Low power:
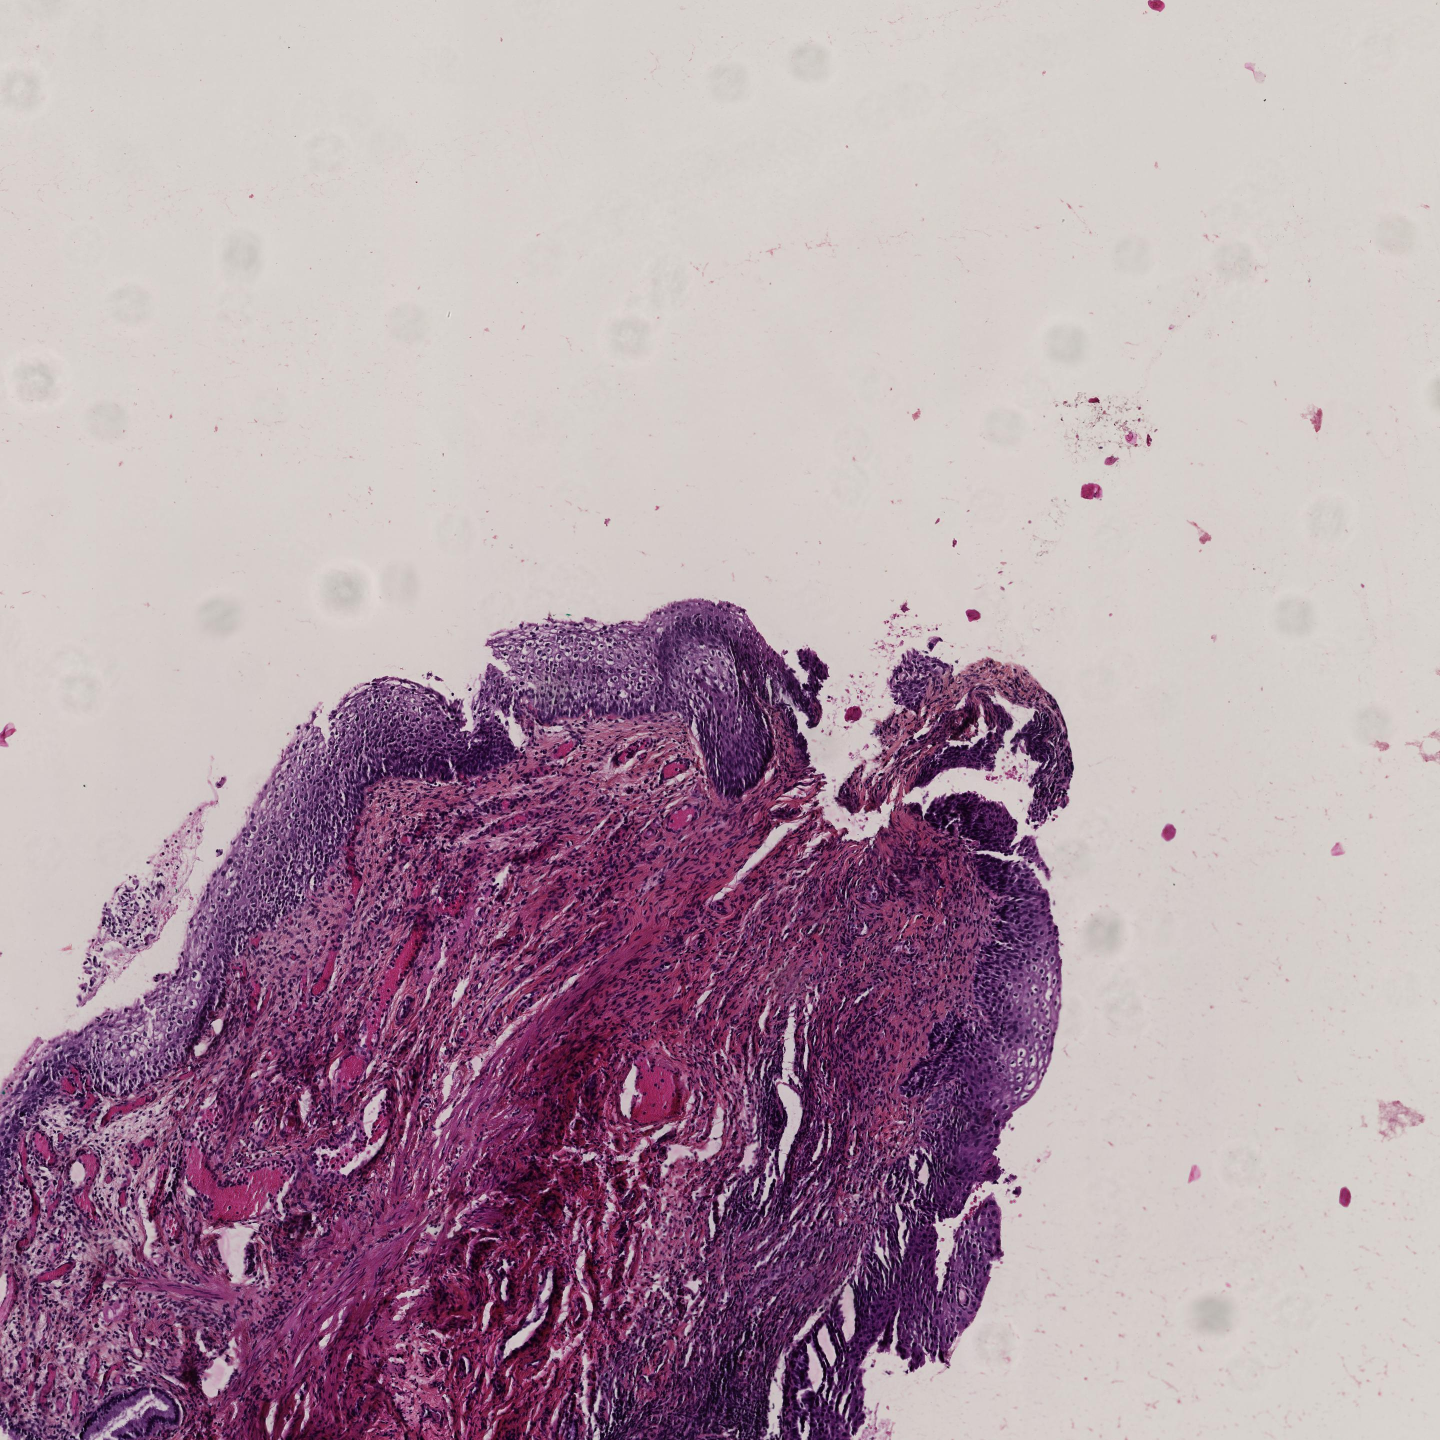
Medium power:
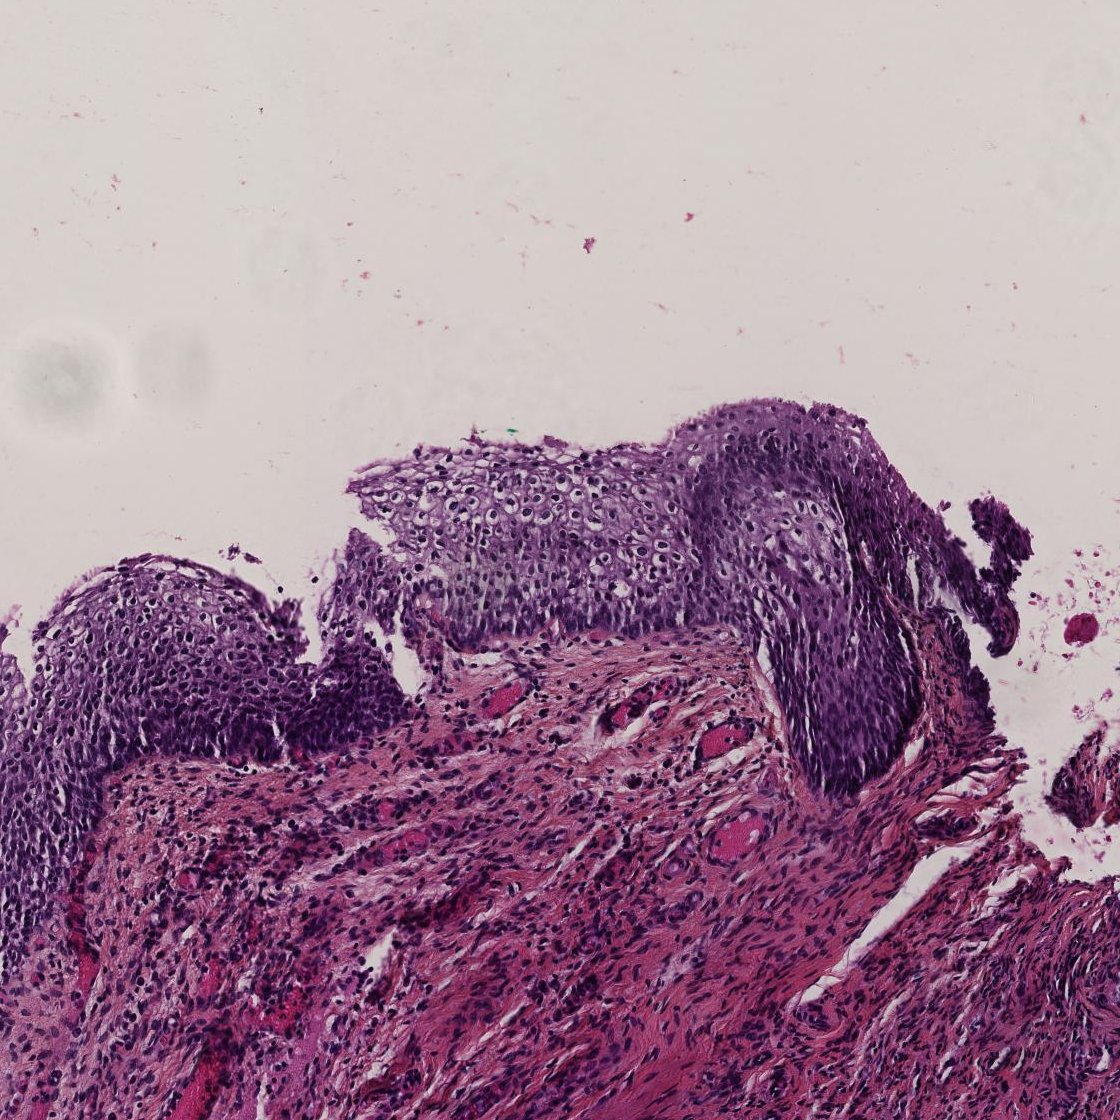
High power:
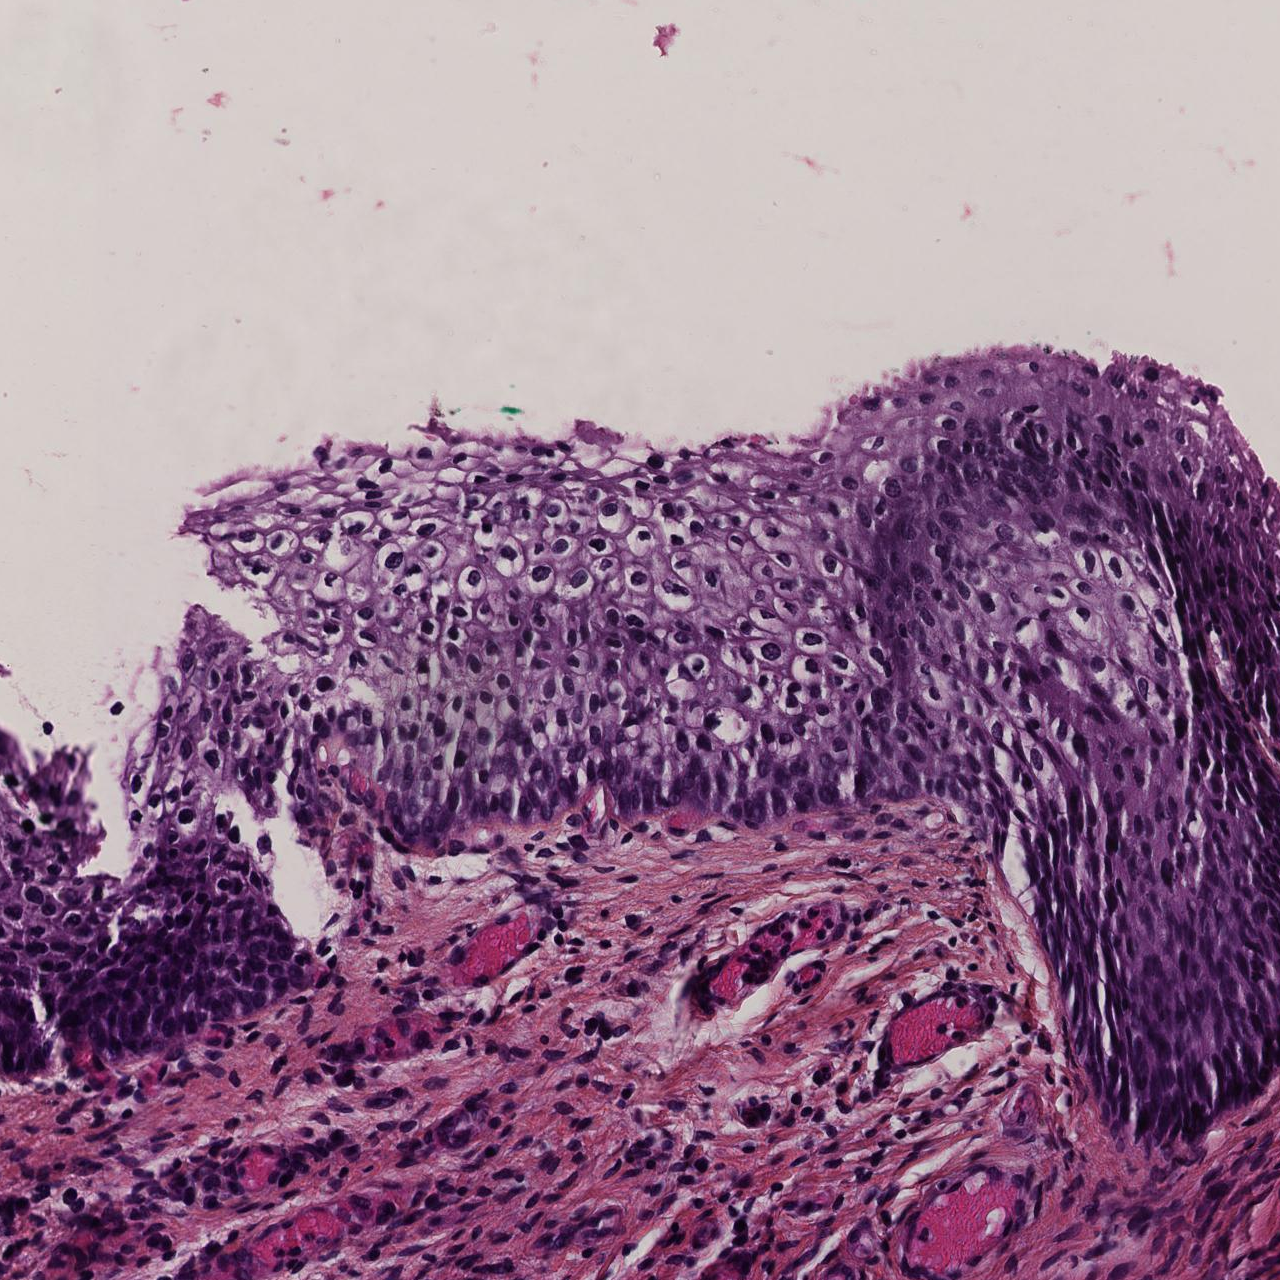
Biopsy of the uterine cervix.
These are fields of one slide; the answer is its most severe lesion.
Slide grade: LSIL (low-grade squamous intraepithelial lesion).